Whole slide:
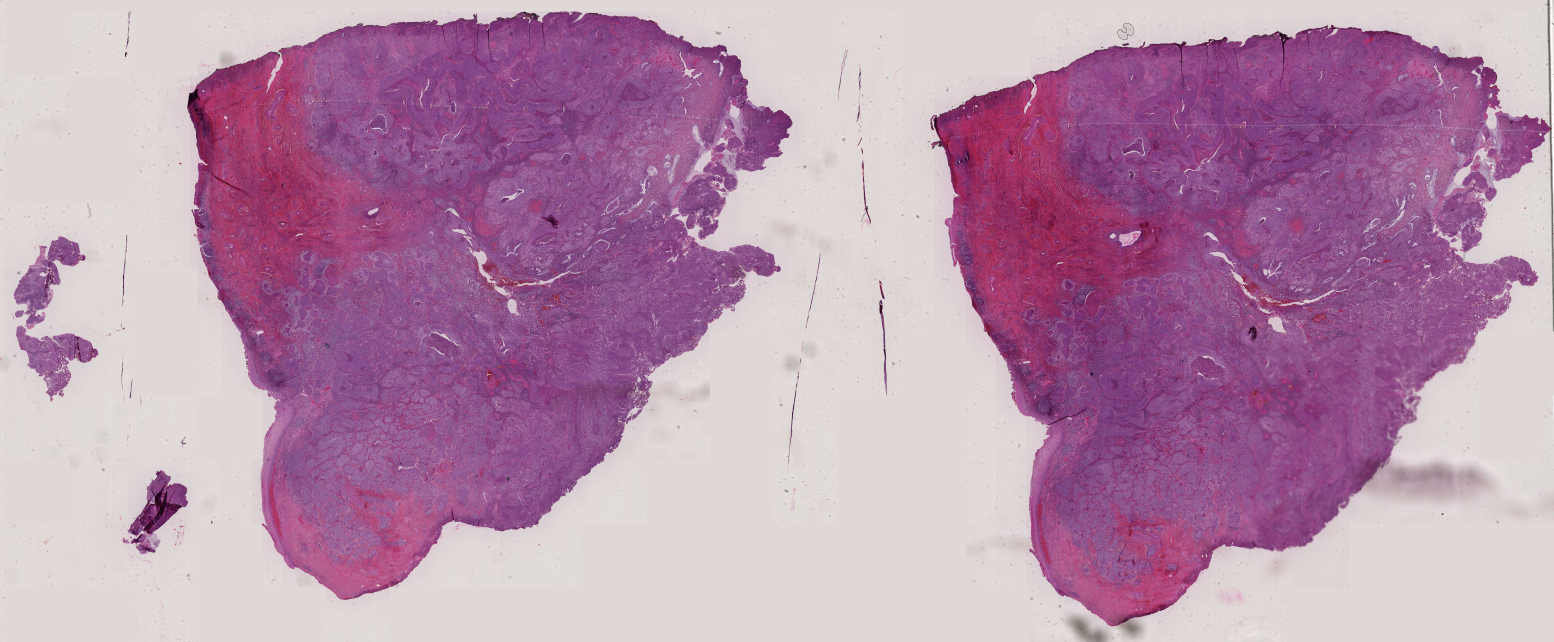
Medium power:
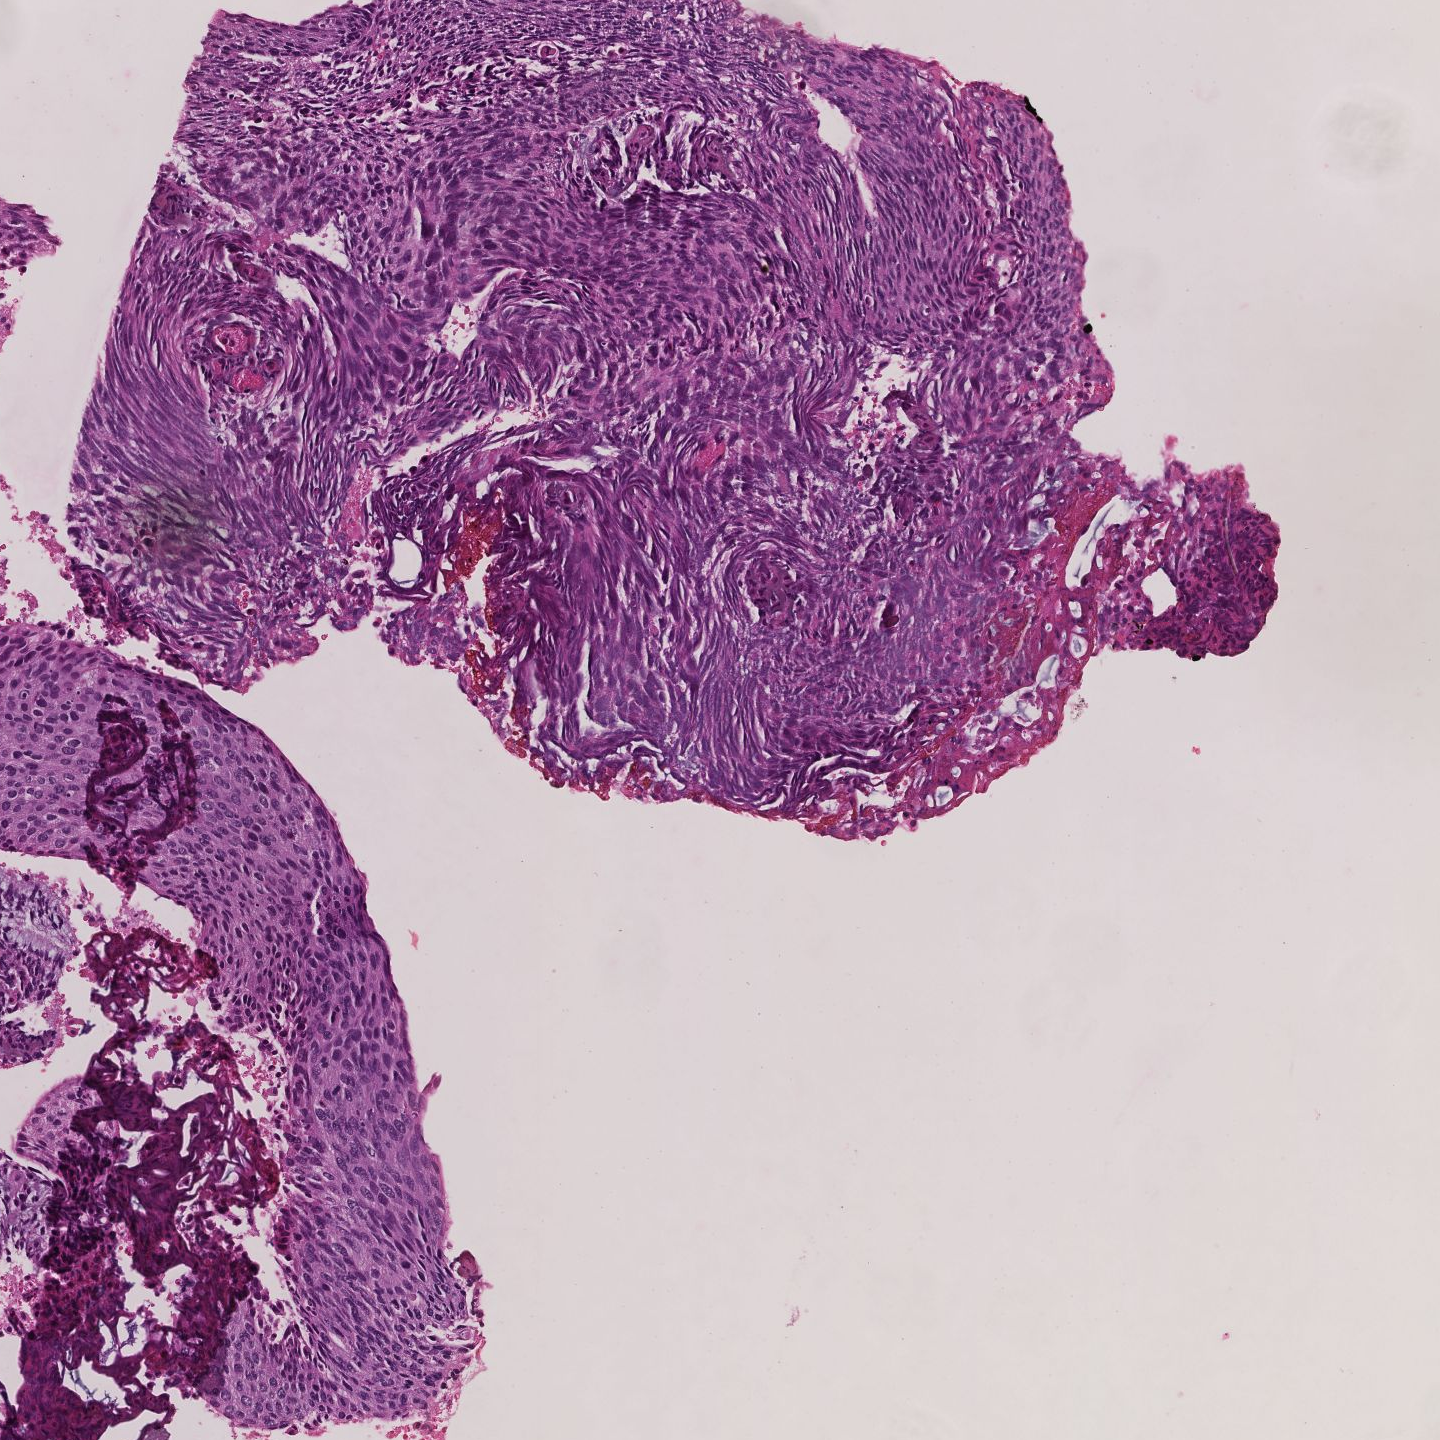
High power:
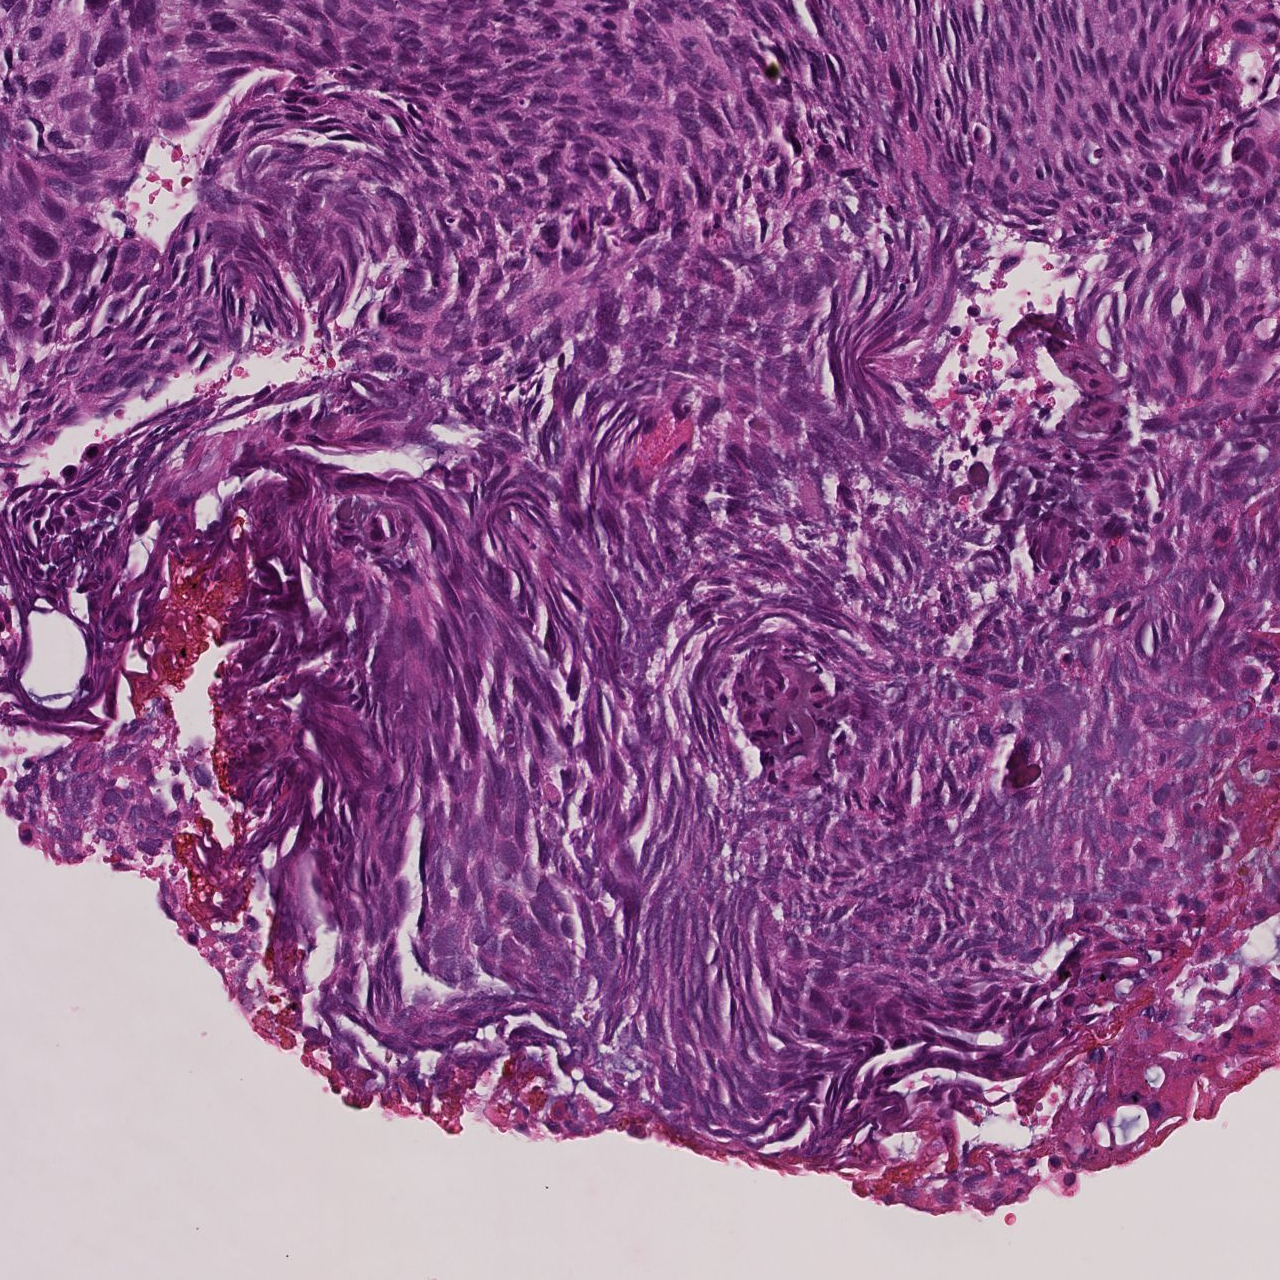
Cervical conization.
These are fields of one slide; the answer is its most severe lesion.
Slide grade: invasive squamous carcinoma.